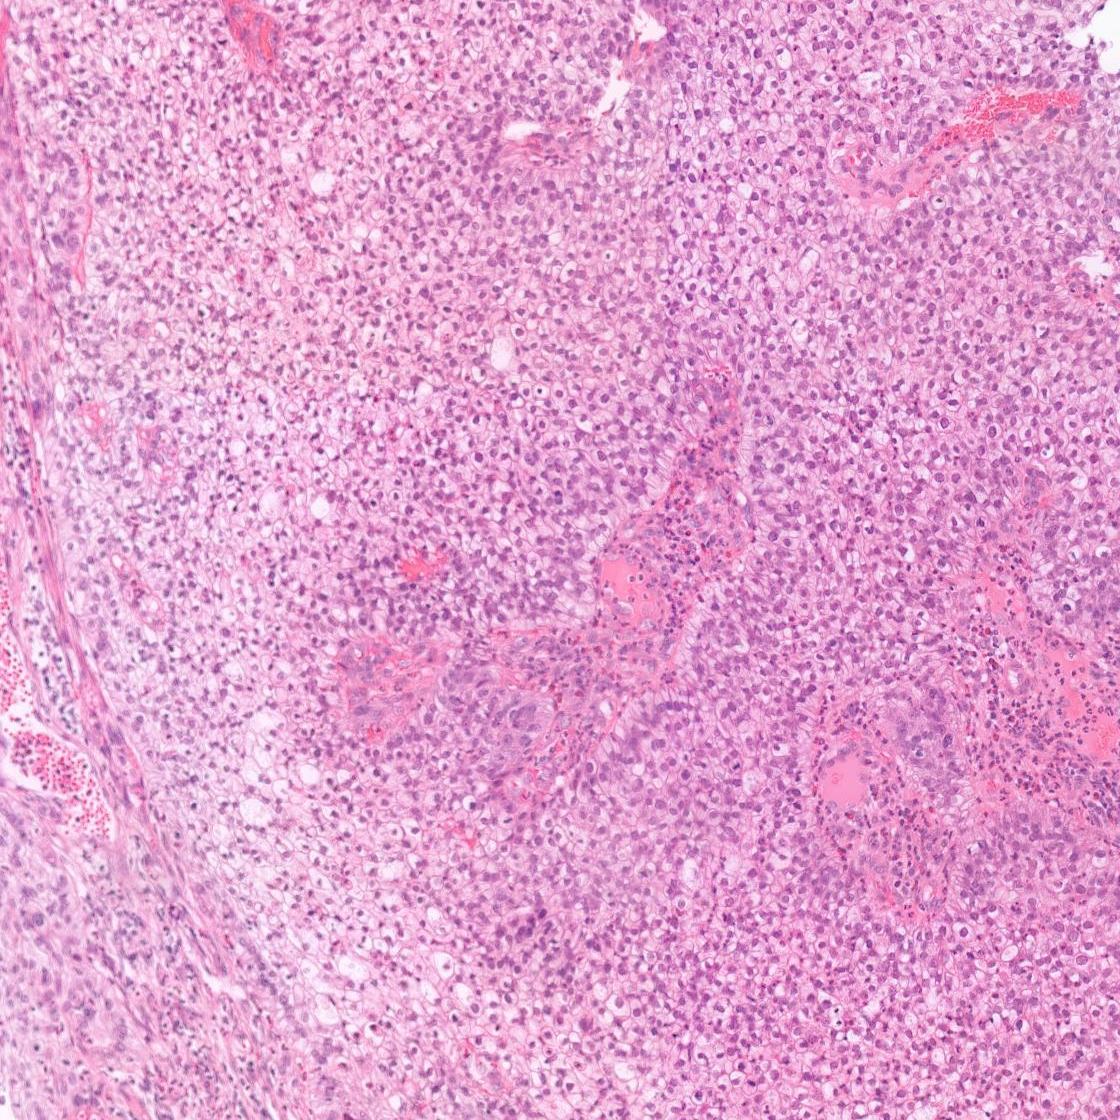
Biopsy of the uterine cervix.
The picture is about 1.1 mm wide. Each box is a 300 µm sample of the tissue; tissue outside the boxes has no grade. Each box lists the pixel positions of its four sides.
Invasive cancer (squamous carcinoma): left=286, top=500, right=596, bottom=809; left=782, top=624, right=1092, bottom=933